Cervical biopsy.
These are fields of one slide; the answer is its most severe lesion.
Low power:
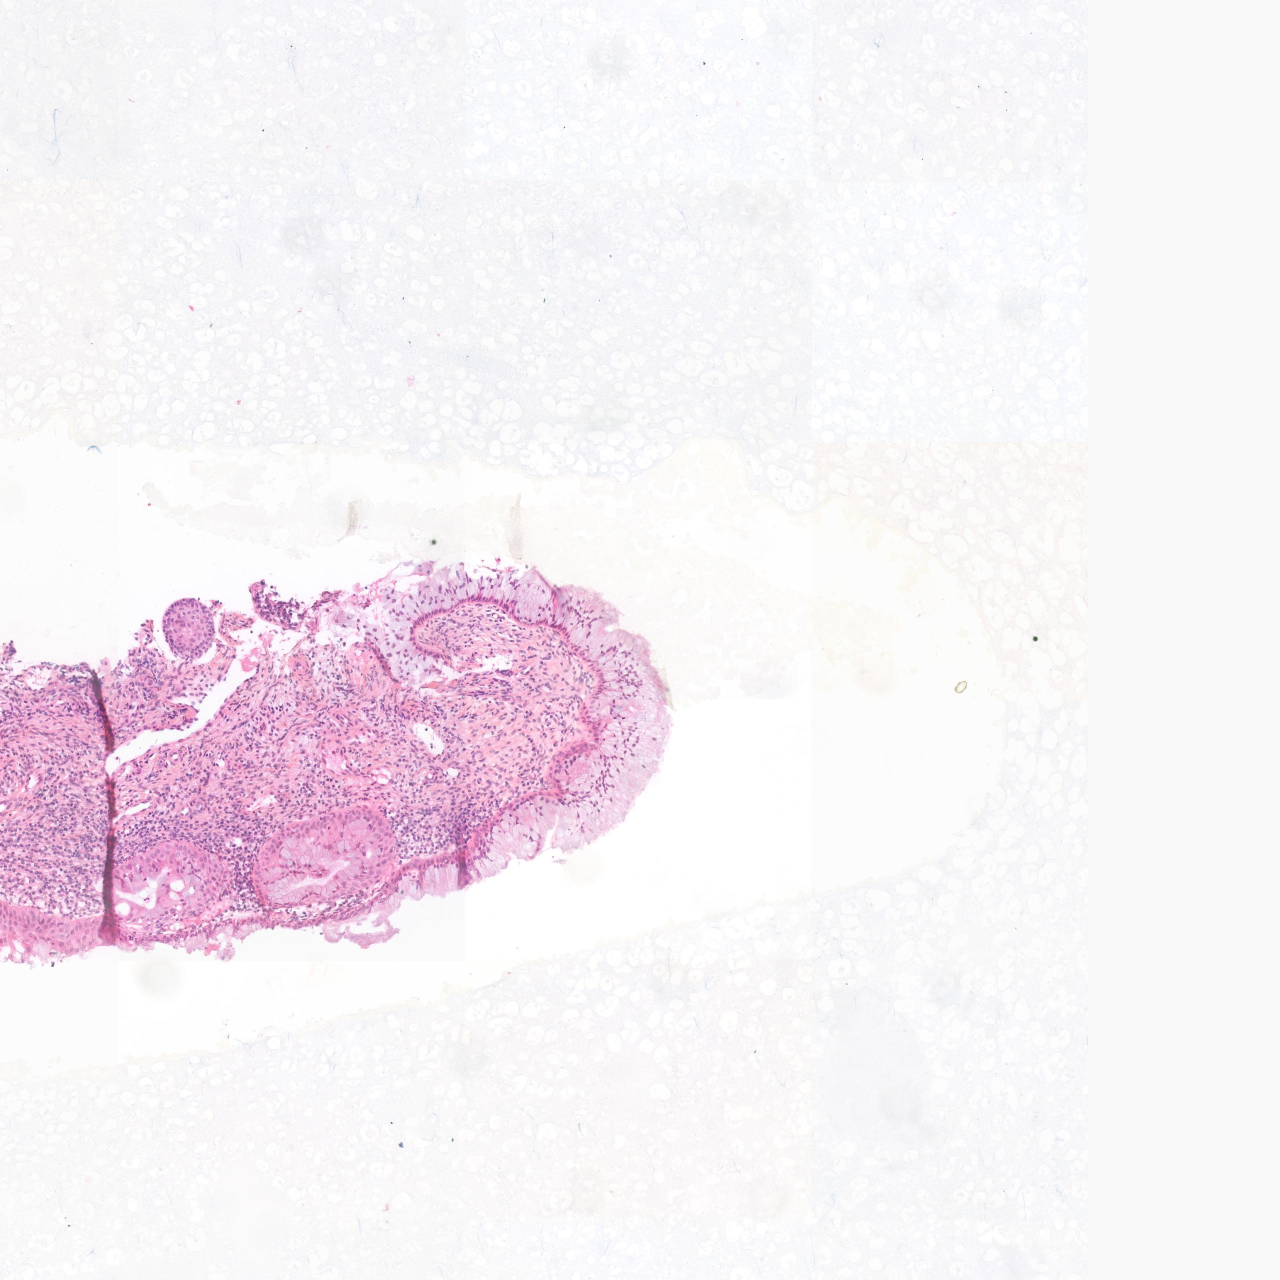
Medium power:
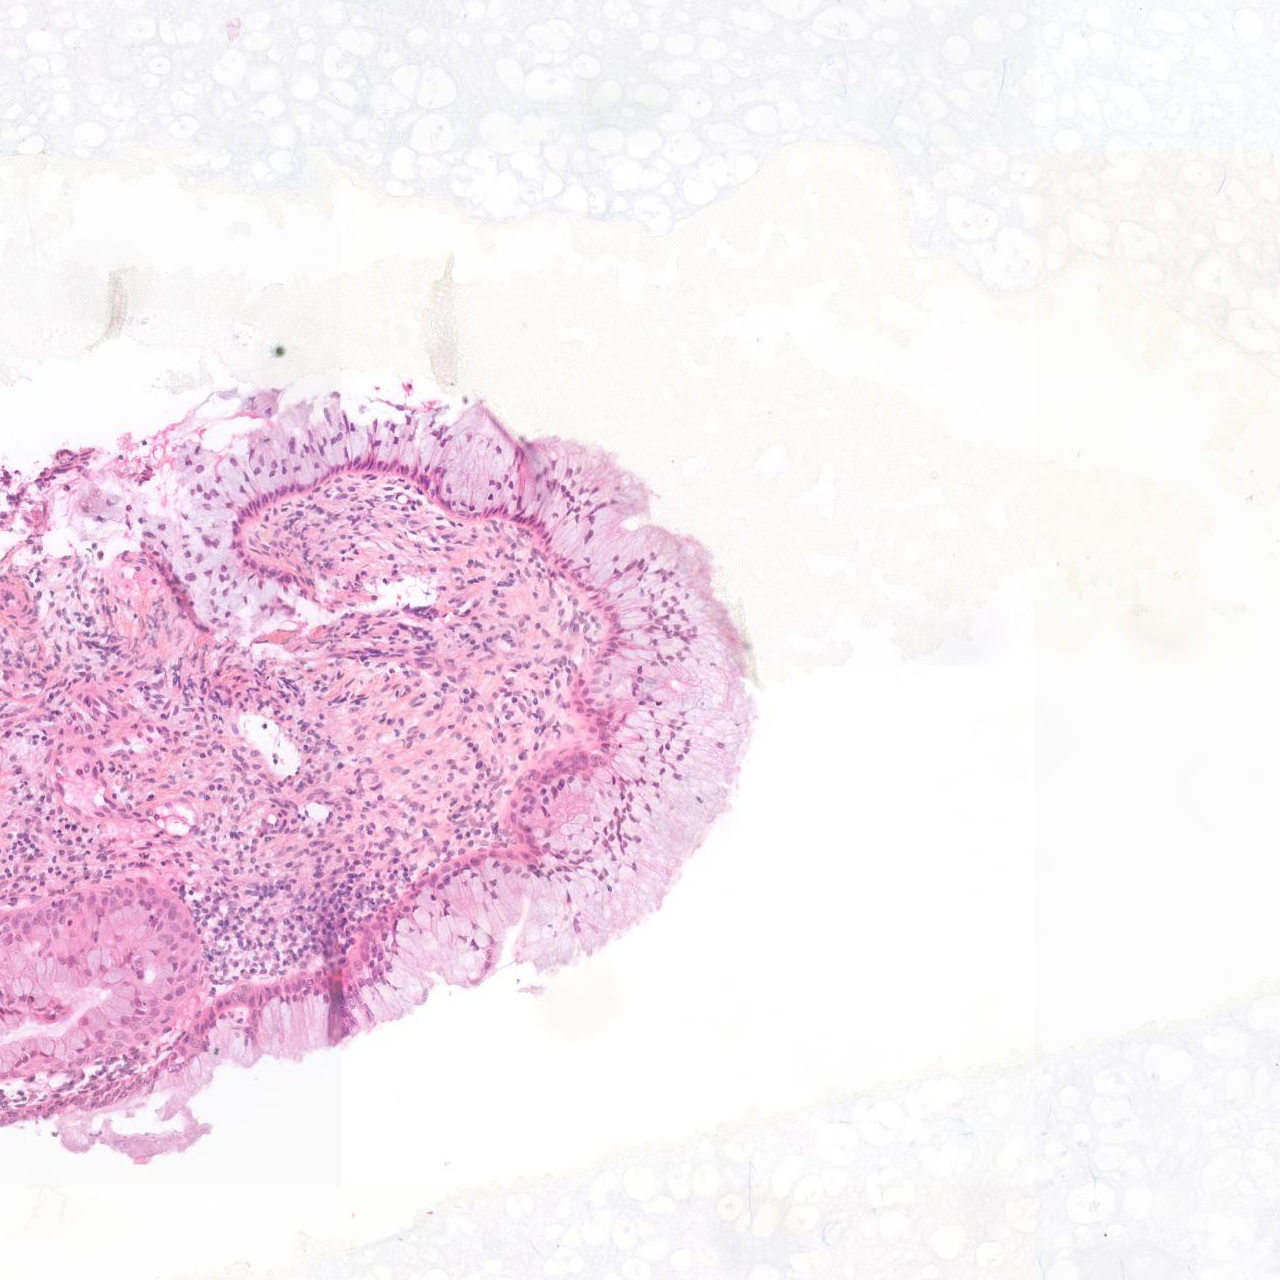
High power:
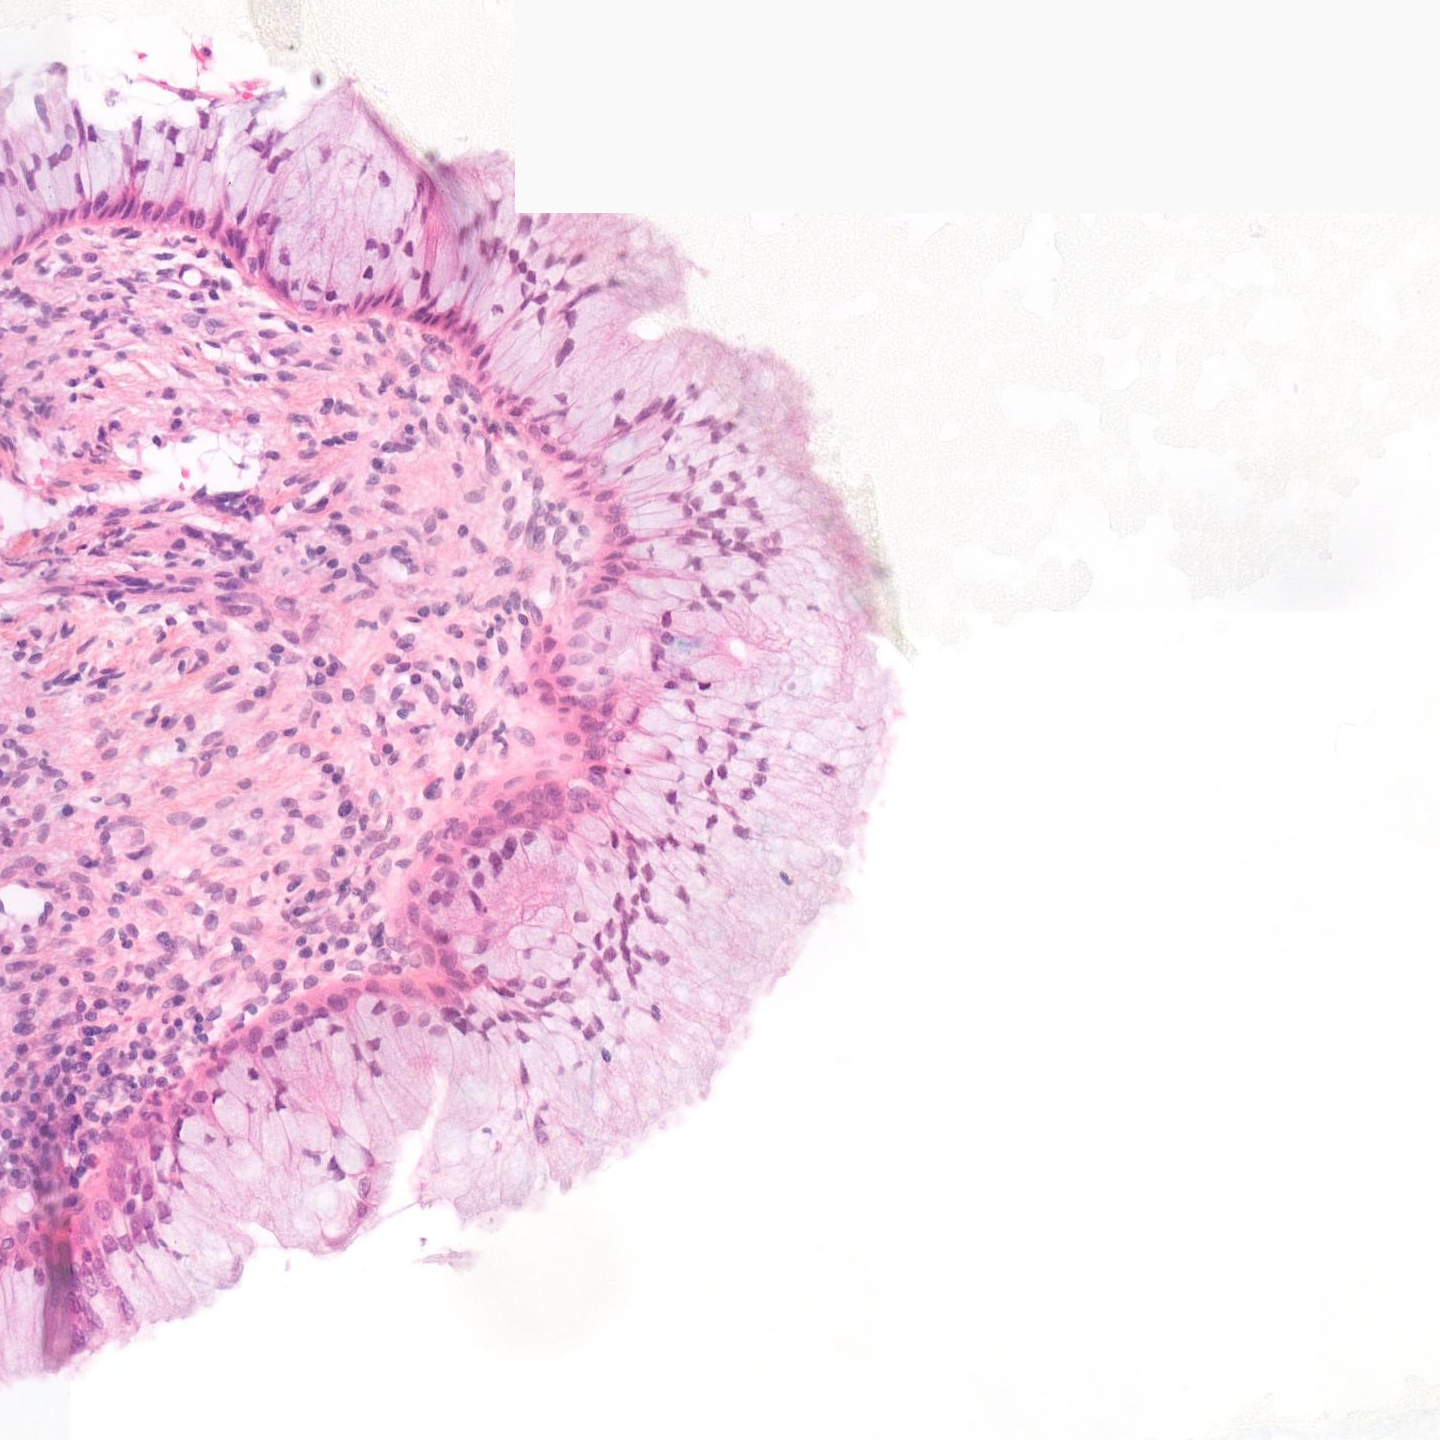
Benign (normal or subnormal).